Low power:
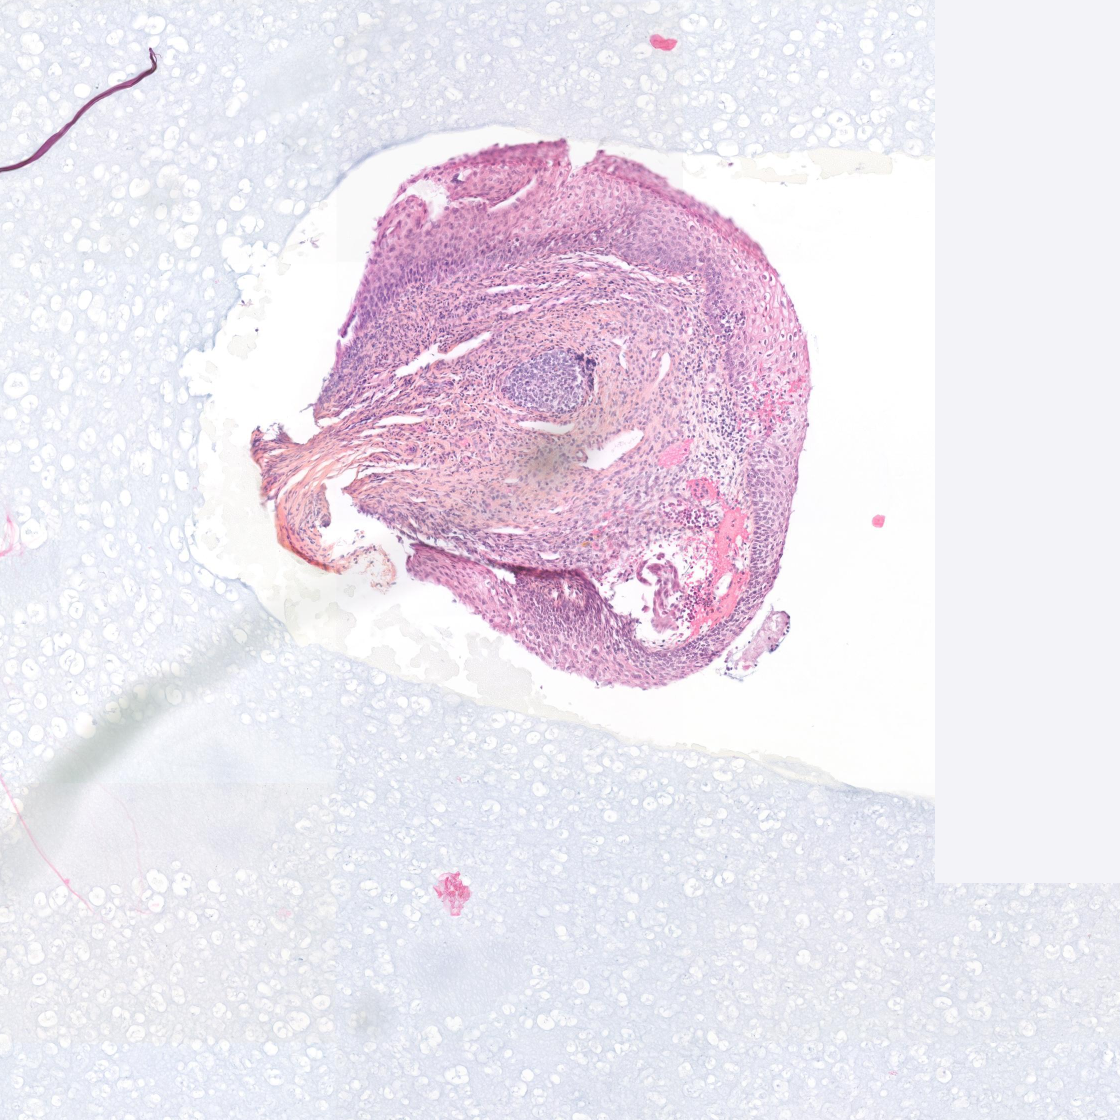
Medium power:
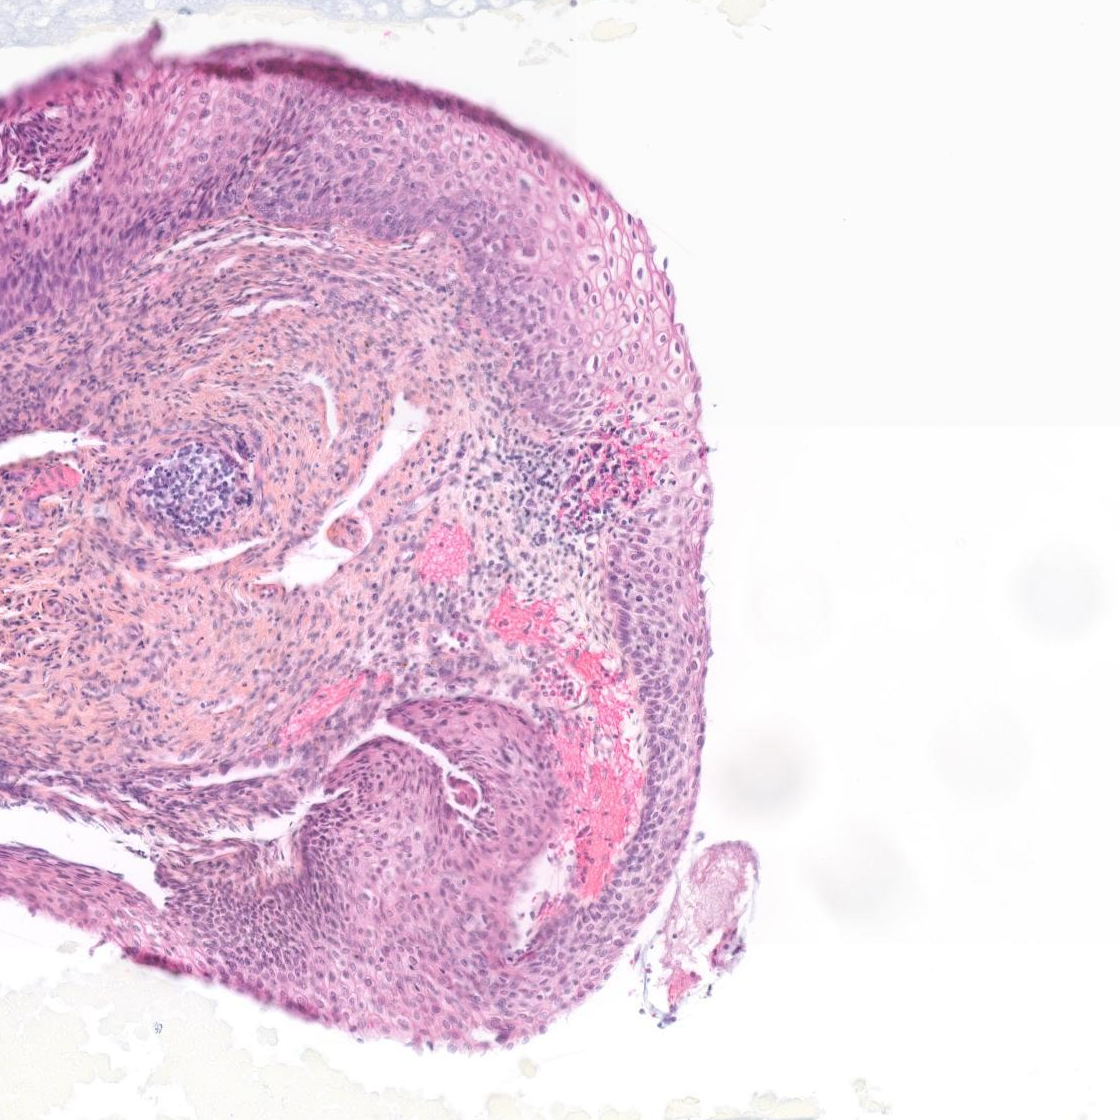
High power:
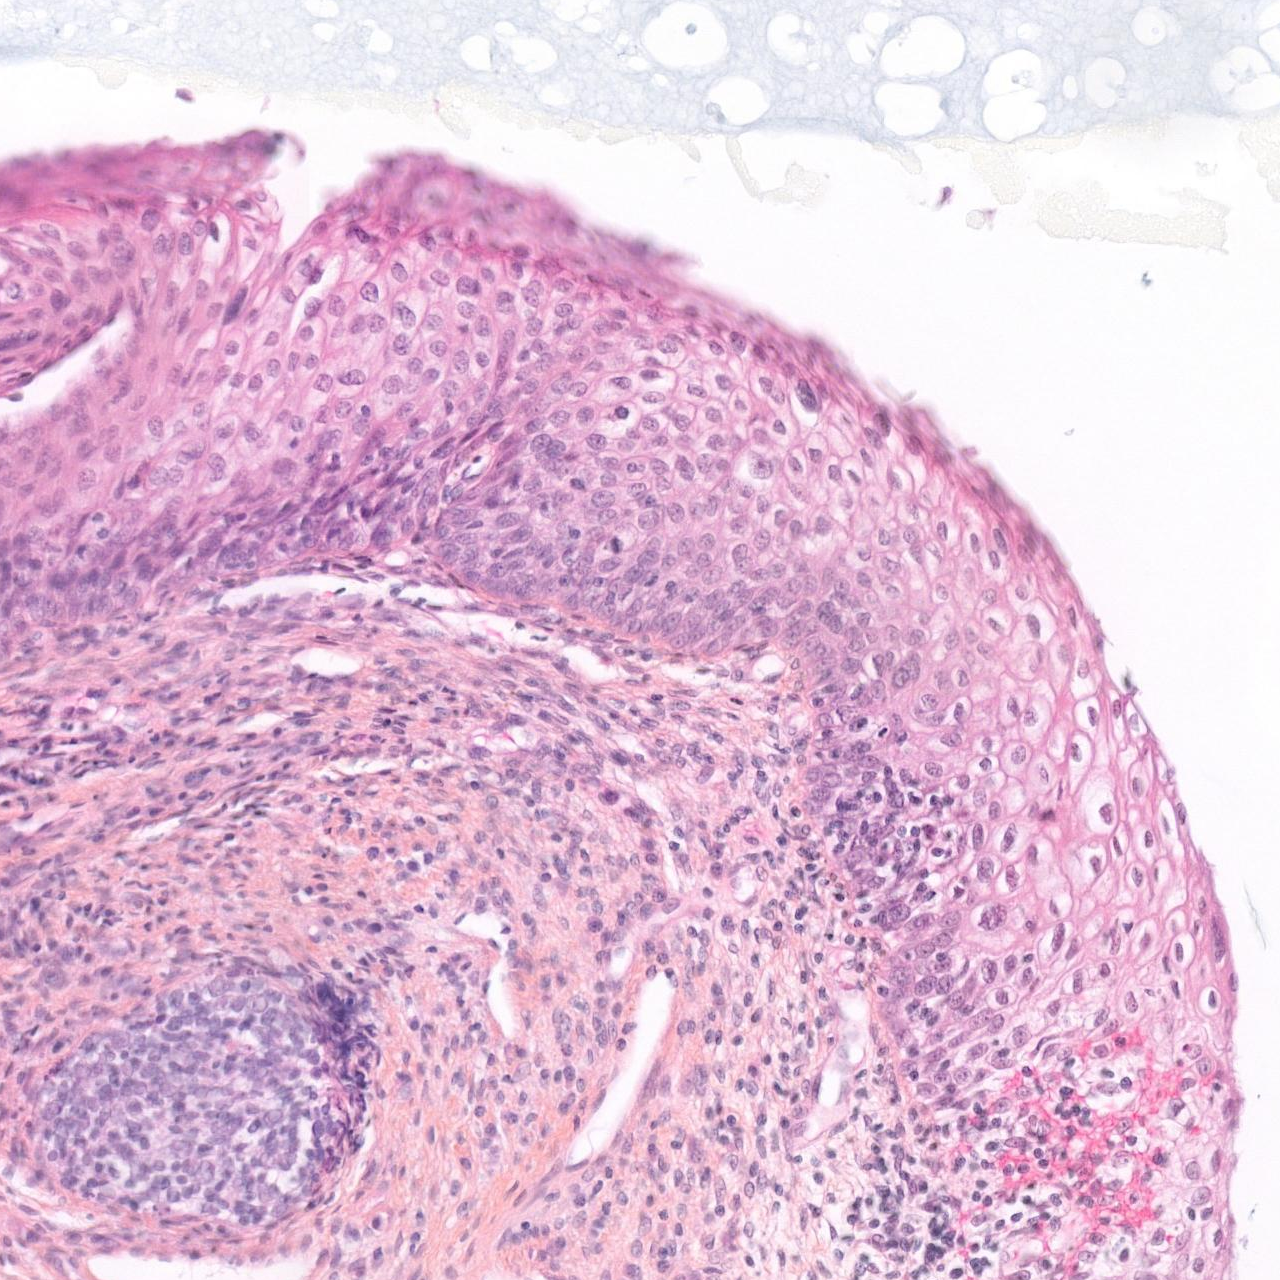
Cervical biopsy.
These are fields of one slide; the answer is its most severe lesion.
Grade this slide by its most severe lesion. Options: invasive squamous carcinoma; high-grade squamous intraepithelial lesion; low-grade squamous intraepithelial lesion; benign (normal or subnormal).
Low-grade squamous intraepithelial lesion.